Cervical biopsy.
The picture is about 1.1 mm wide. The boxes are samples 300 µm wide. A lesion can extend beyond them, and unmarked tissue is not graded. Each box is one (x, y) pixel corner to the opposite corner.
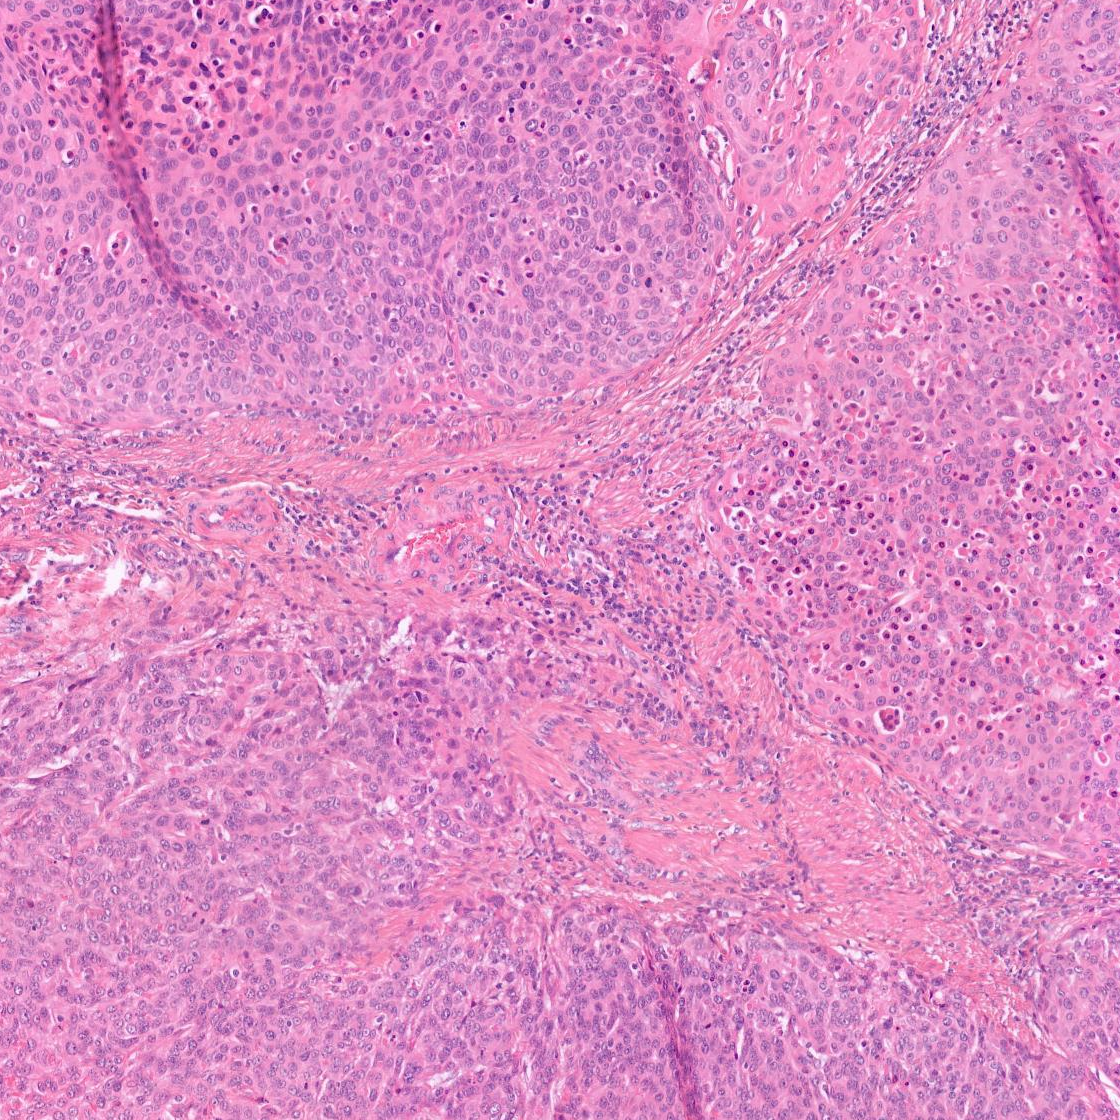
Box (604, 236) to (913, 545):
Invasive cancer (squamous carcinoma).
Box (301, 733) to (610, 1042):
Invasive cancer (squamous carcinoma).